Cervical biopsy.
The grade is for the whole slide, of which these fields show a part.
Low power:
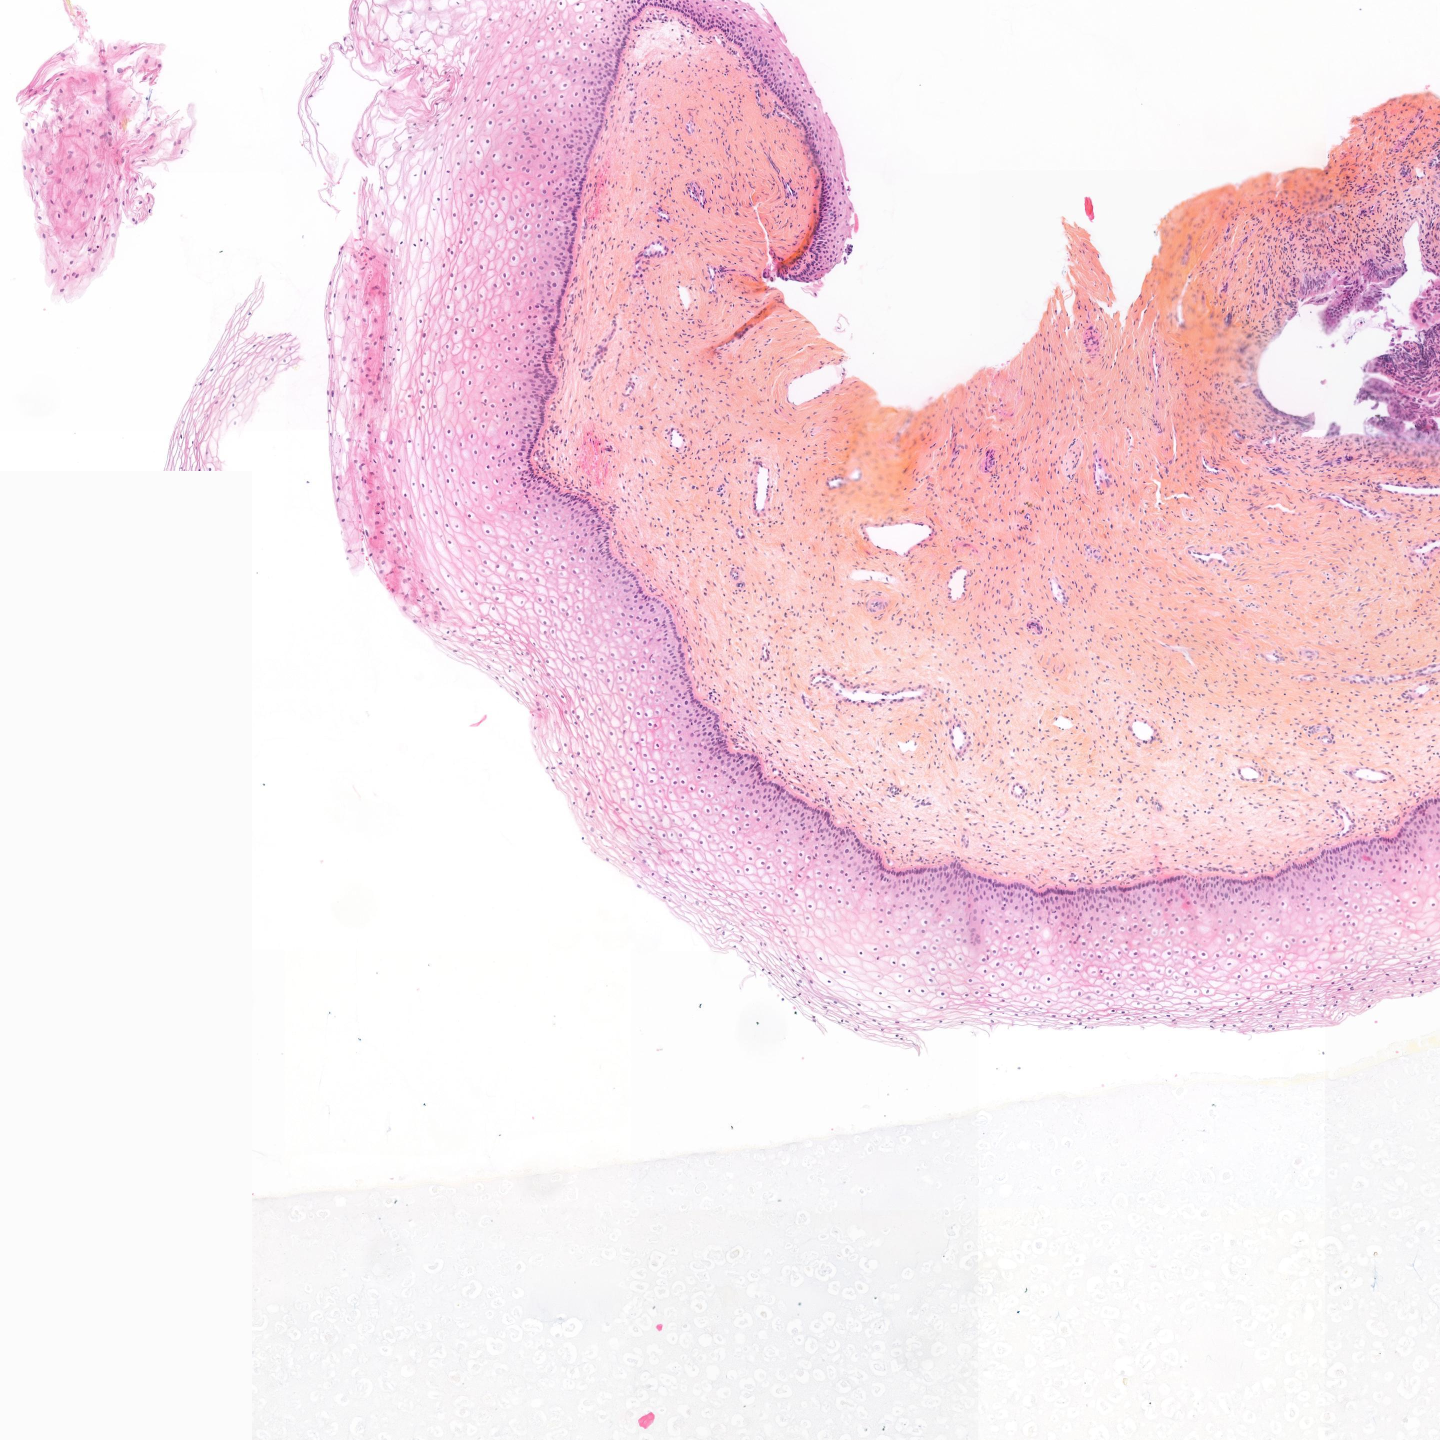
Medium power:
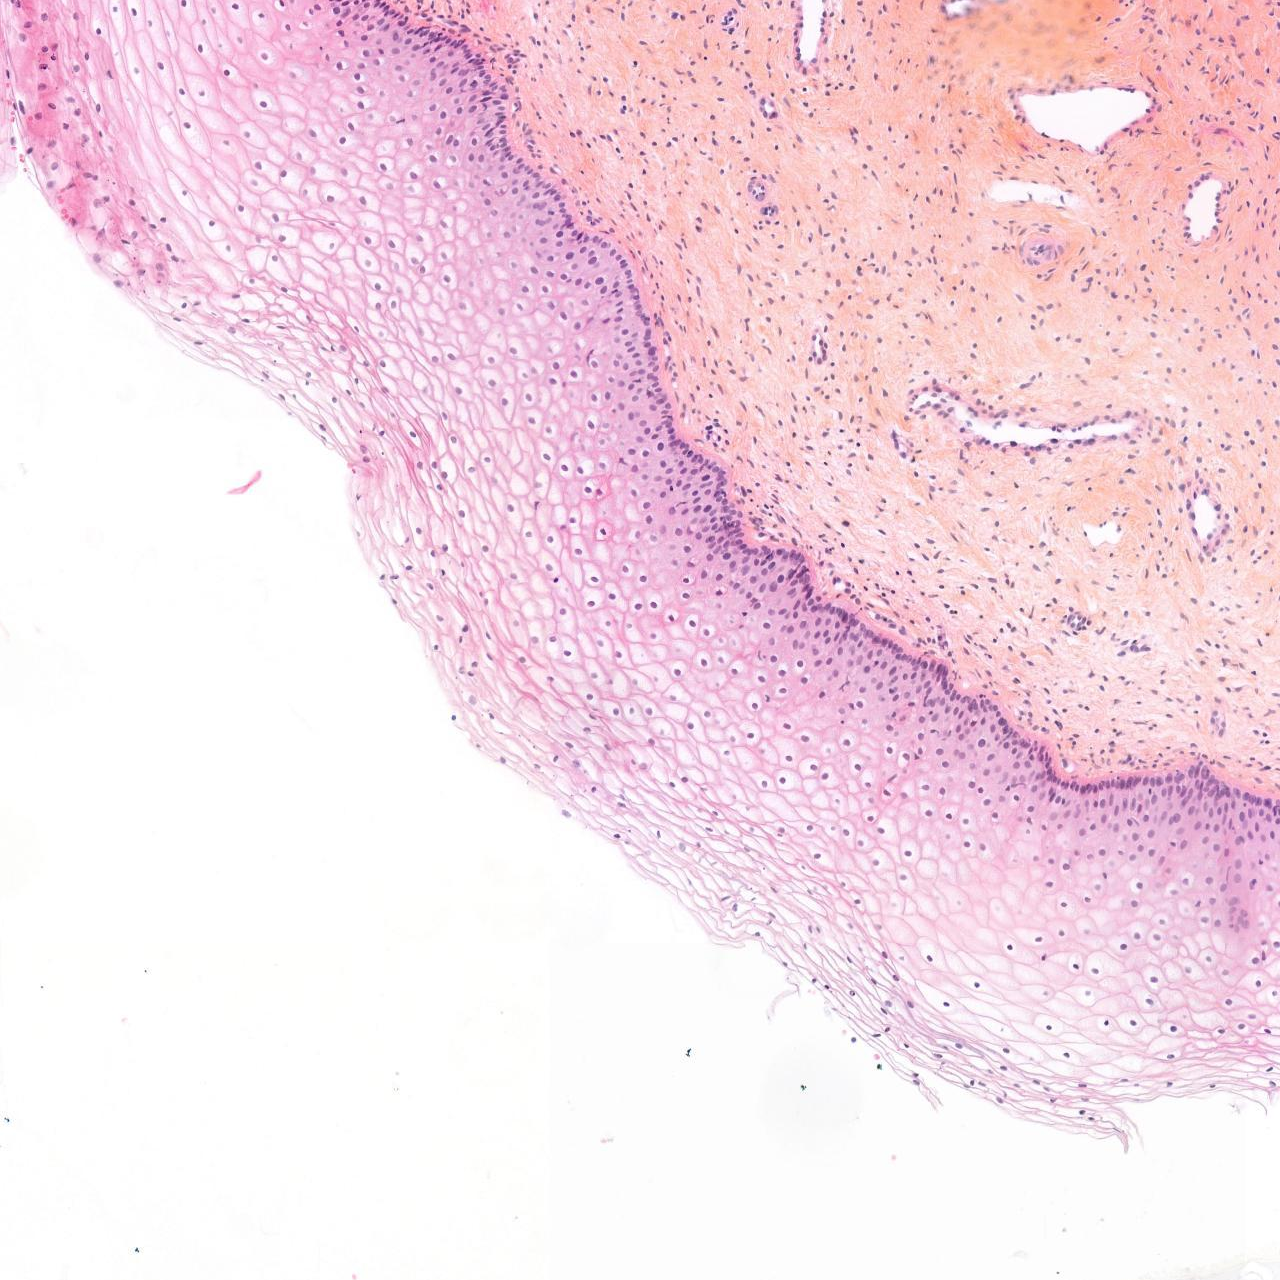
Slide grade: benign (normal or subnormal).